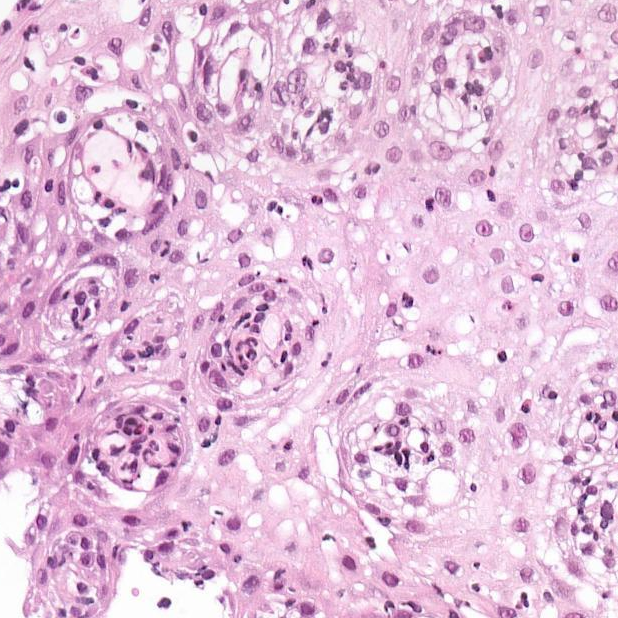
Biopsy of the uterine cervix.
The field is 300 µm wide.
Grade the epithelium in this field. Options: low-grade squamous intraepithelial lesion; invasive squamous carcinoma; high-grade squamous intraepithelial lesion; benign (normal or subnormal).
Benign (normal or subnormal).